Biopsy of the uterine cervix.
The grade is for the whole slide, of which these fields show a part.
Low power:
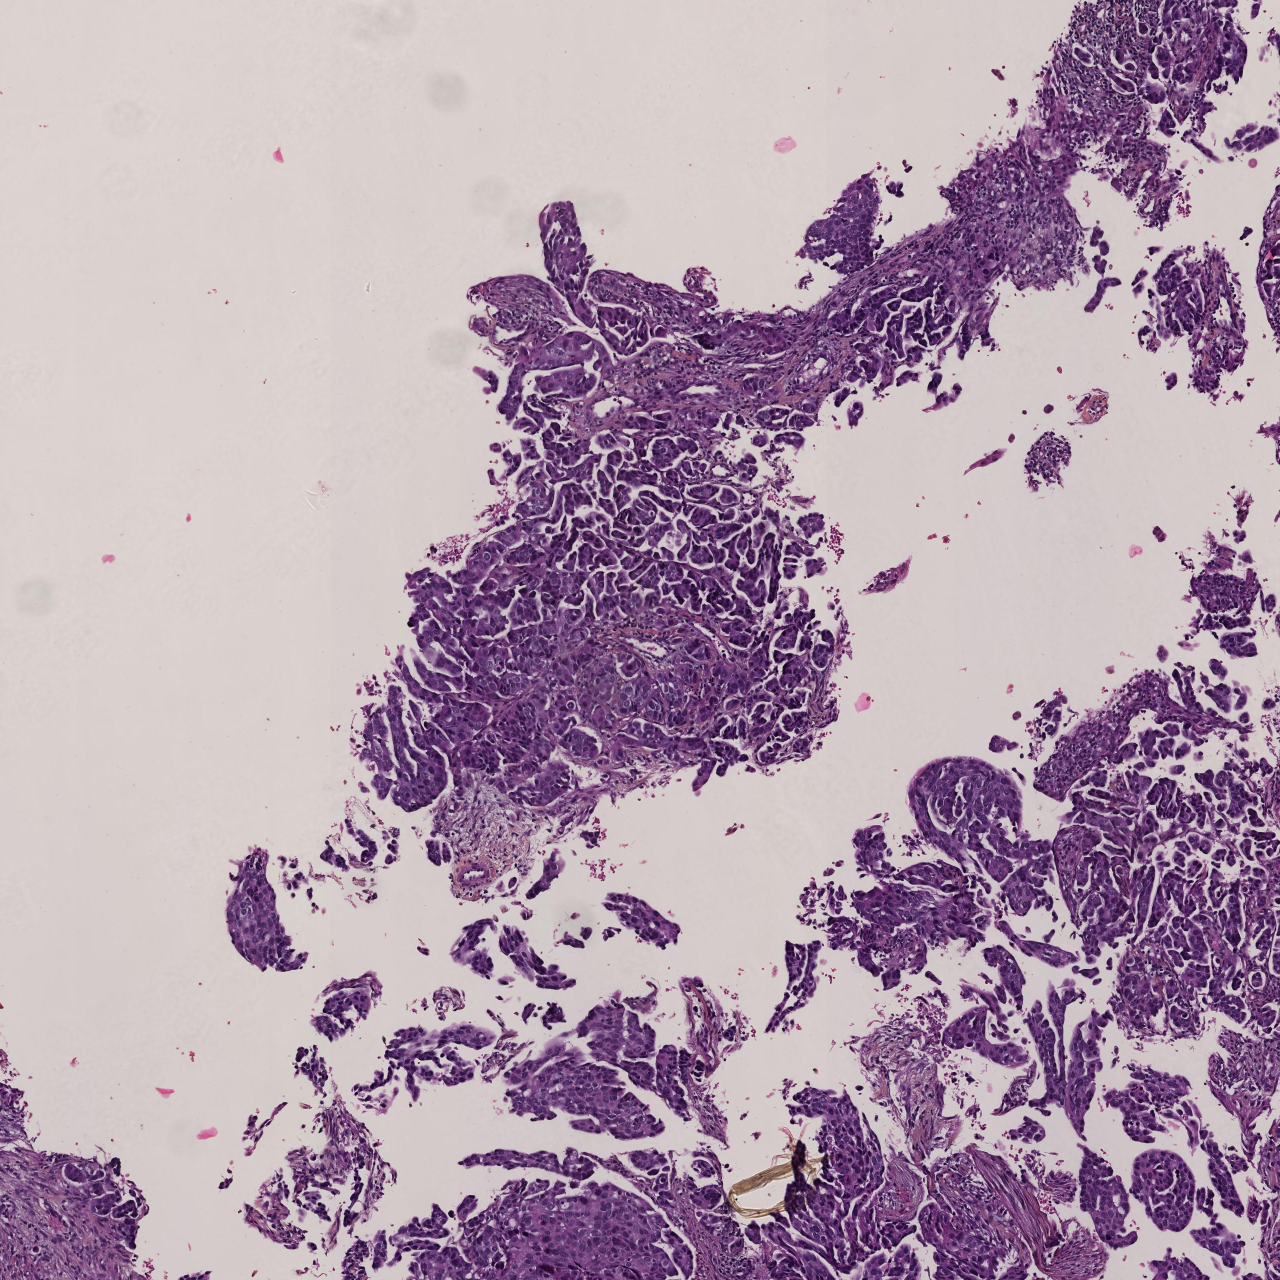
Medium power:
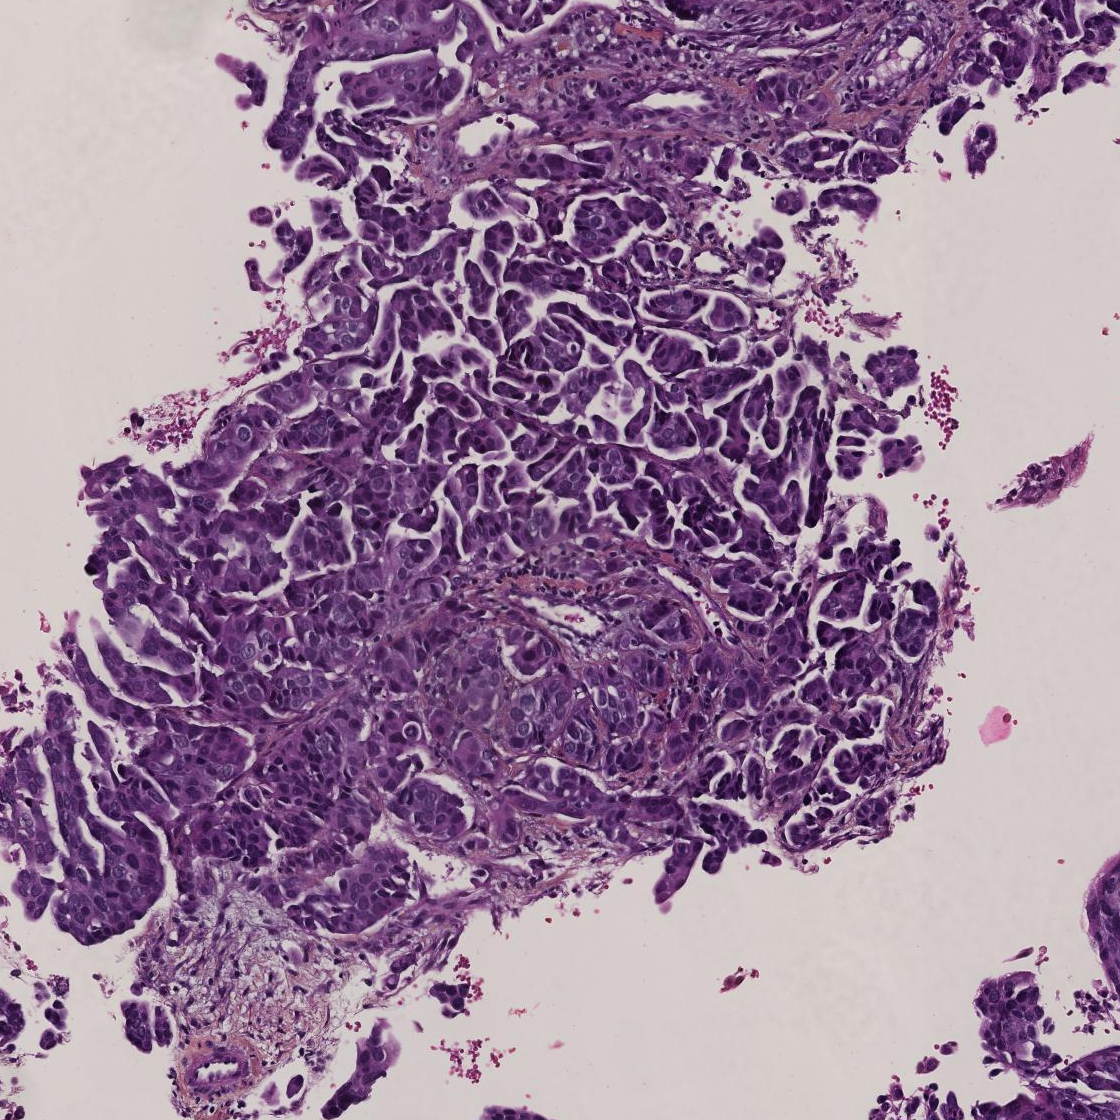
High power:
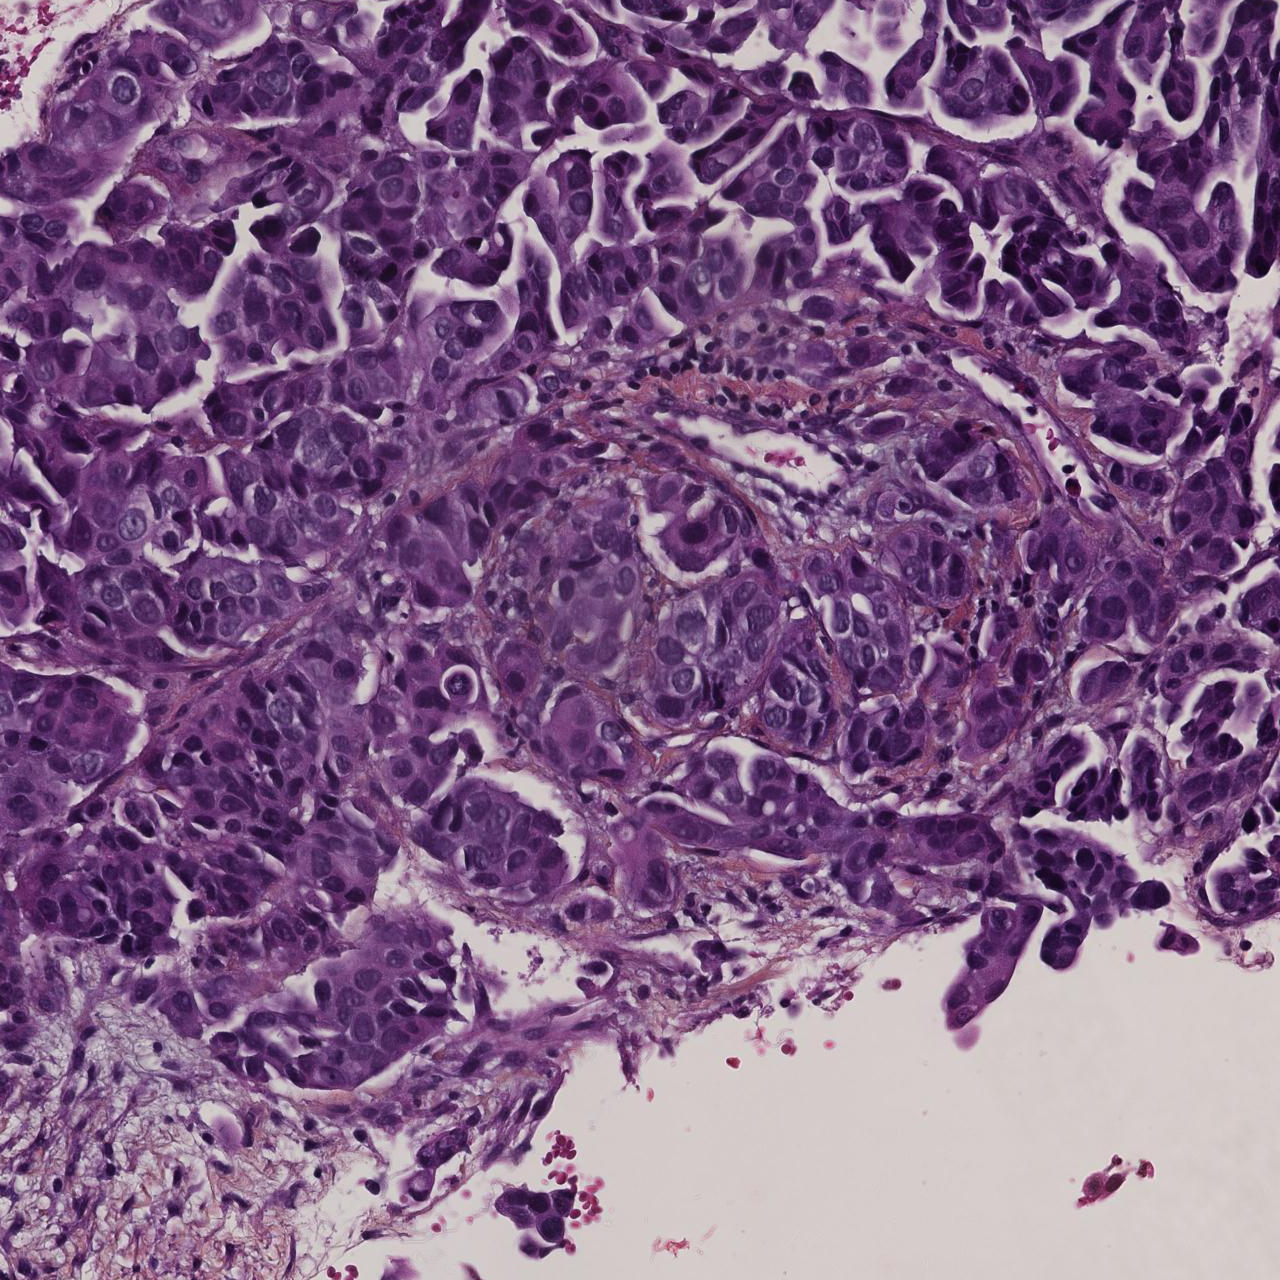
Invasive squamous carcinoma.